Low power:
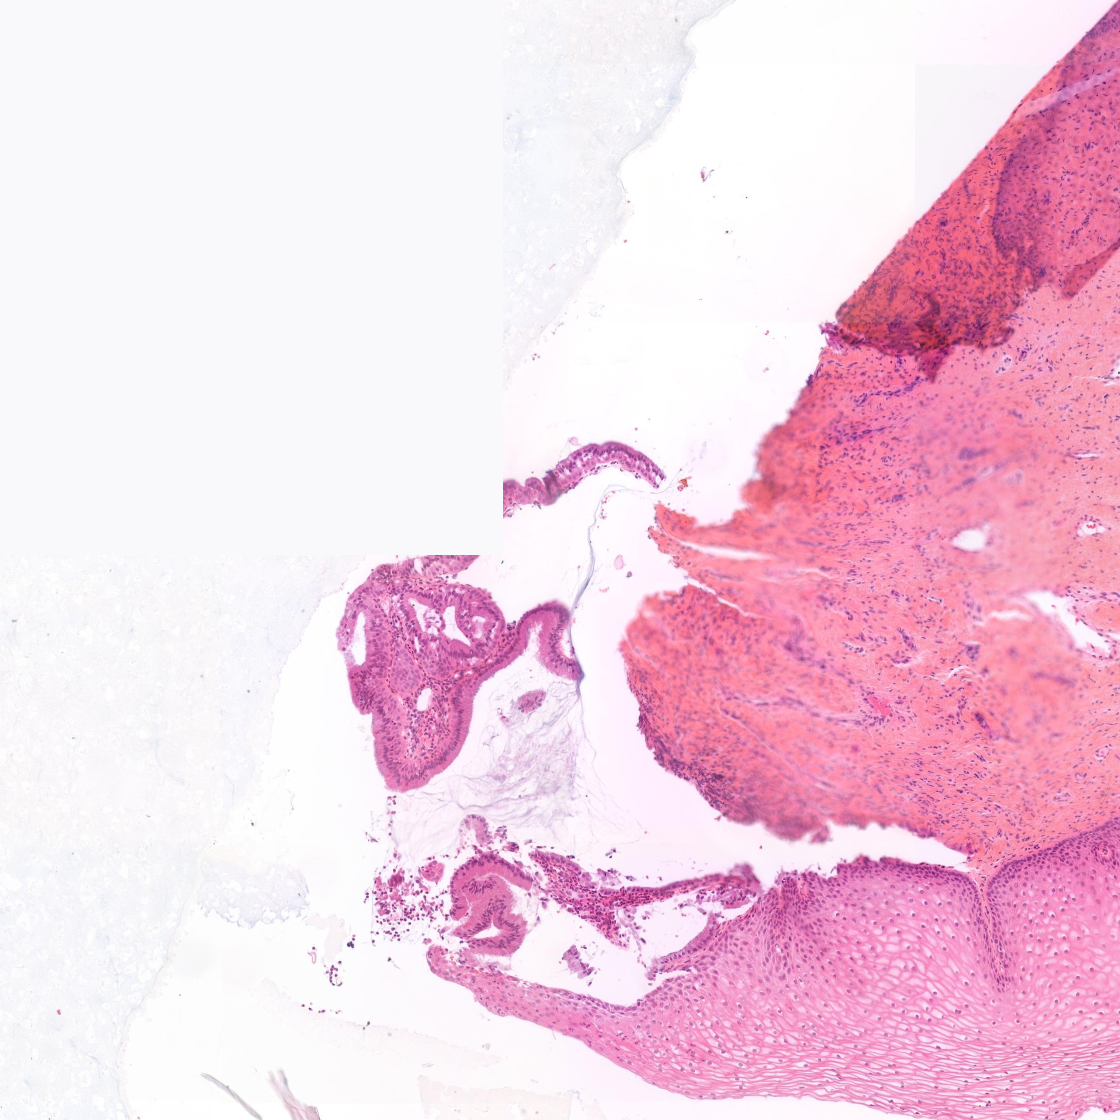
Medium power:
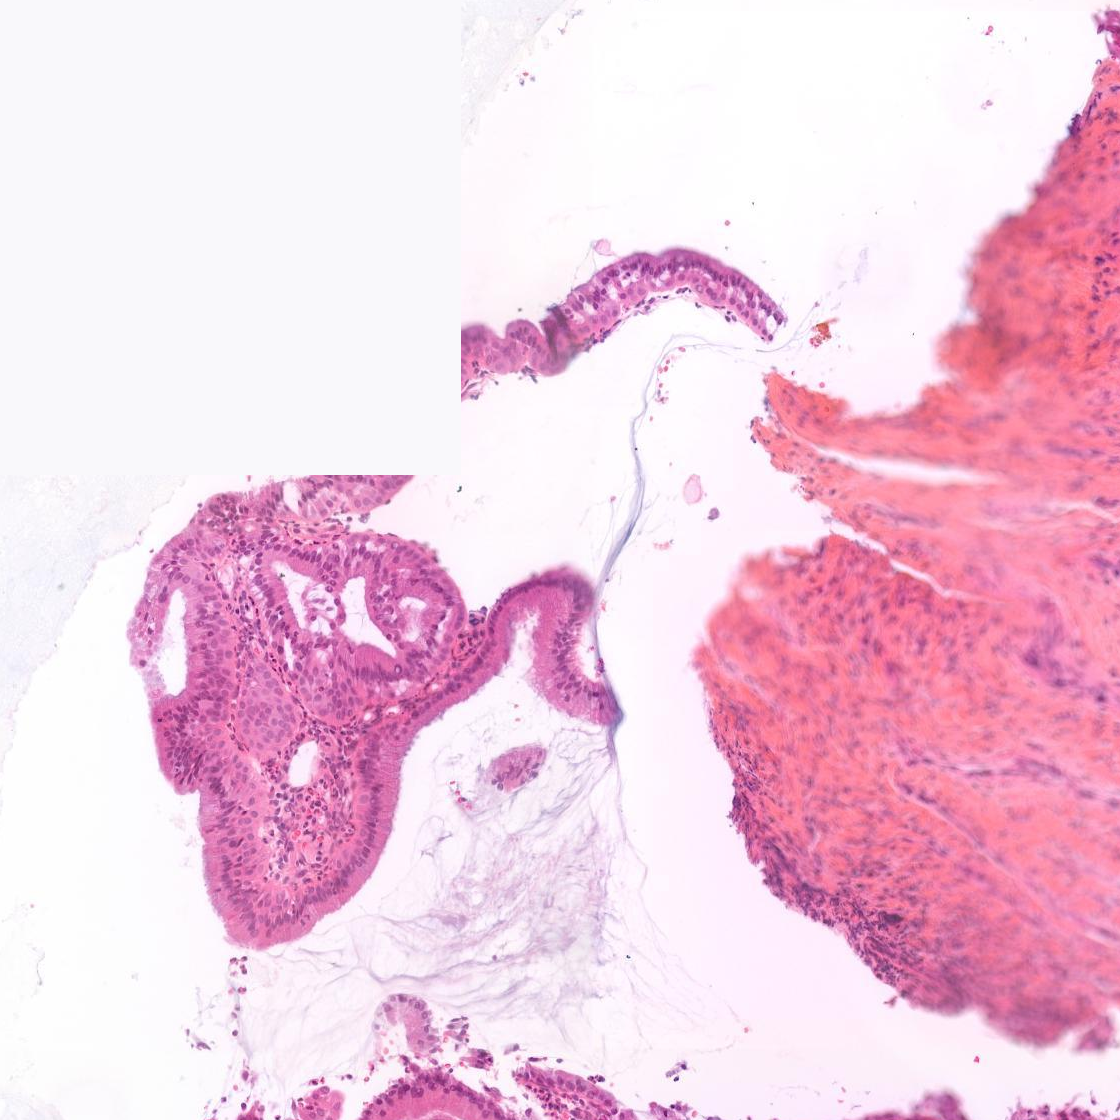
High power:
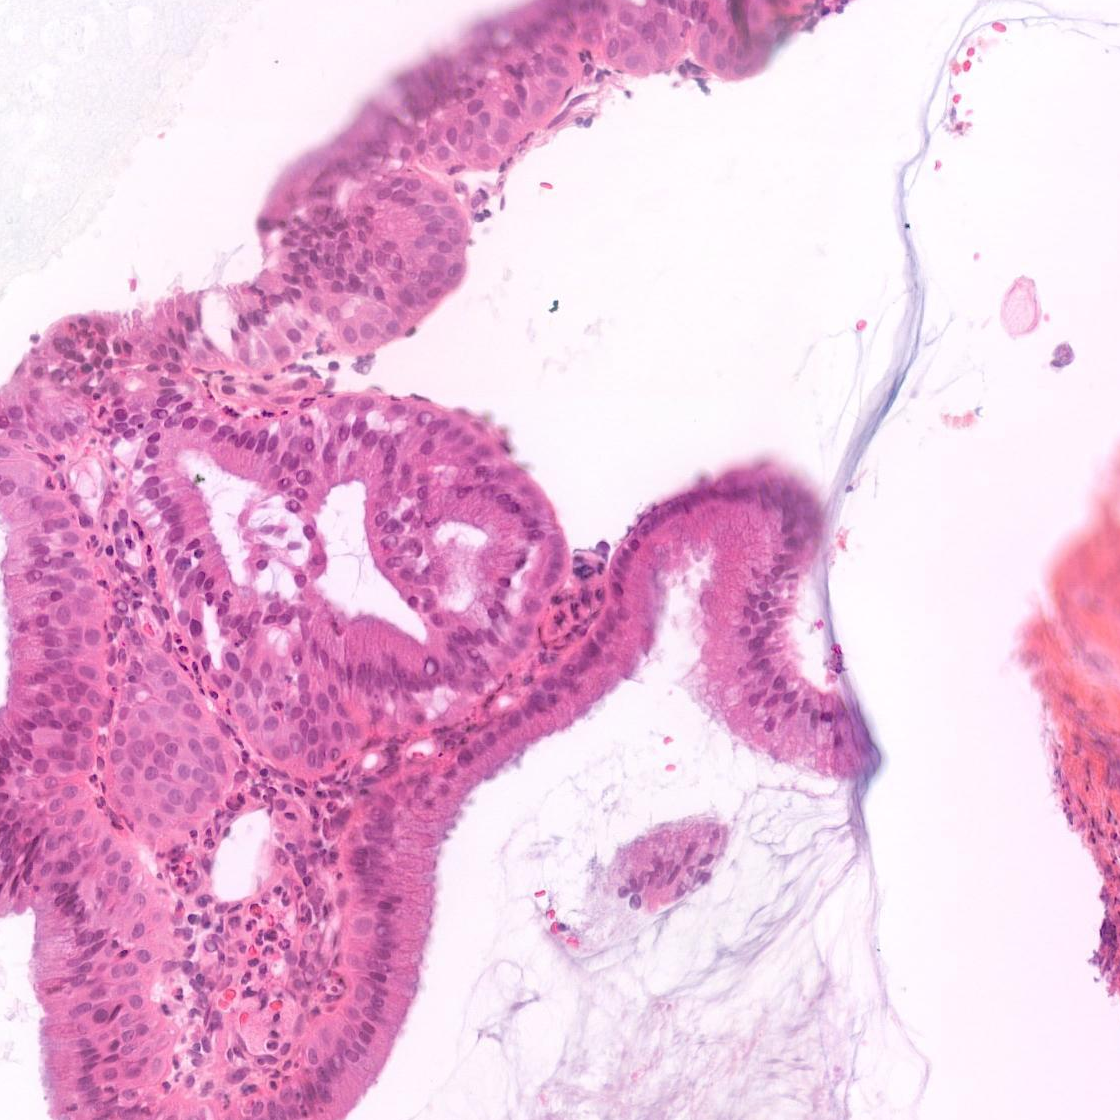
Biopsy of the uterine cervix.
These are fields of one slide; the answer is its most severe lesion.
Most severe finding on the slide: benign (normal or subnormal).